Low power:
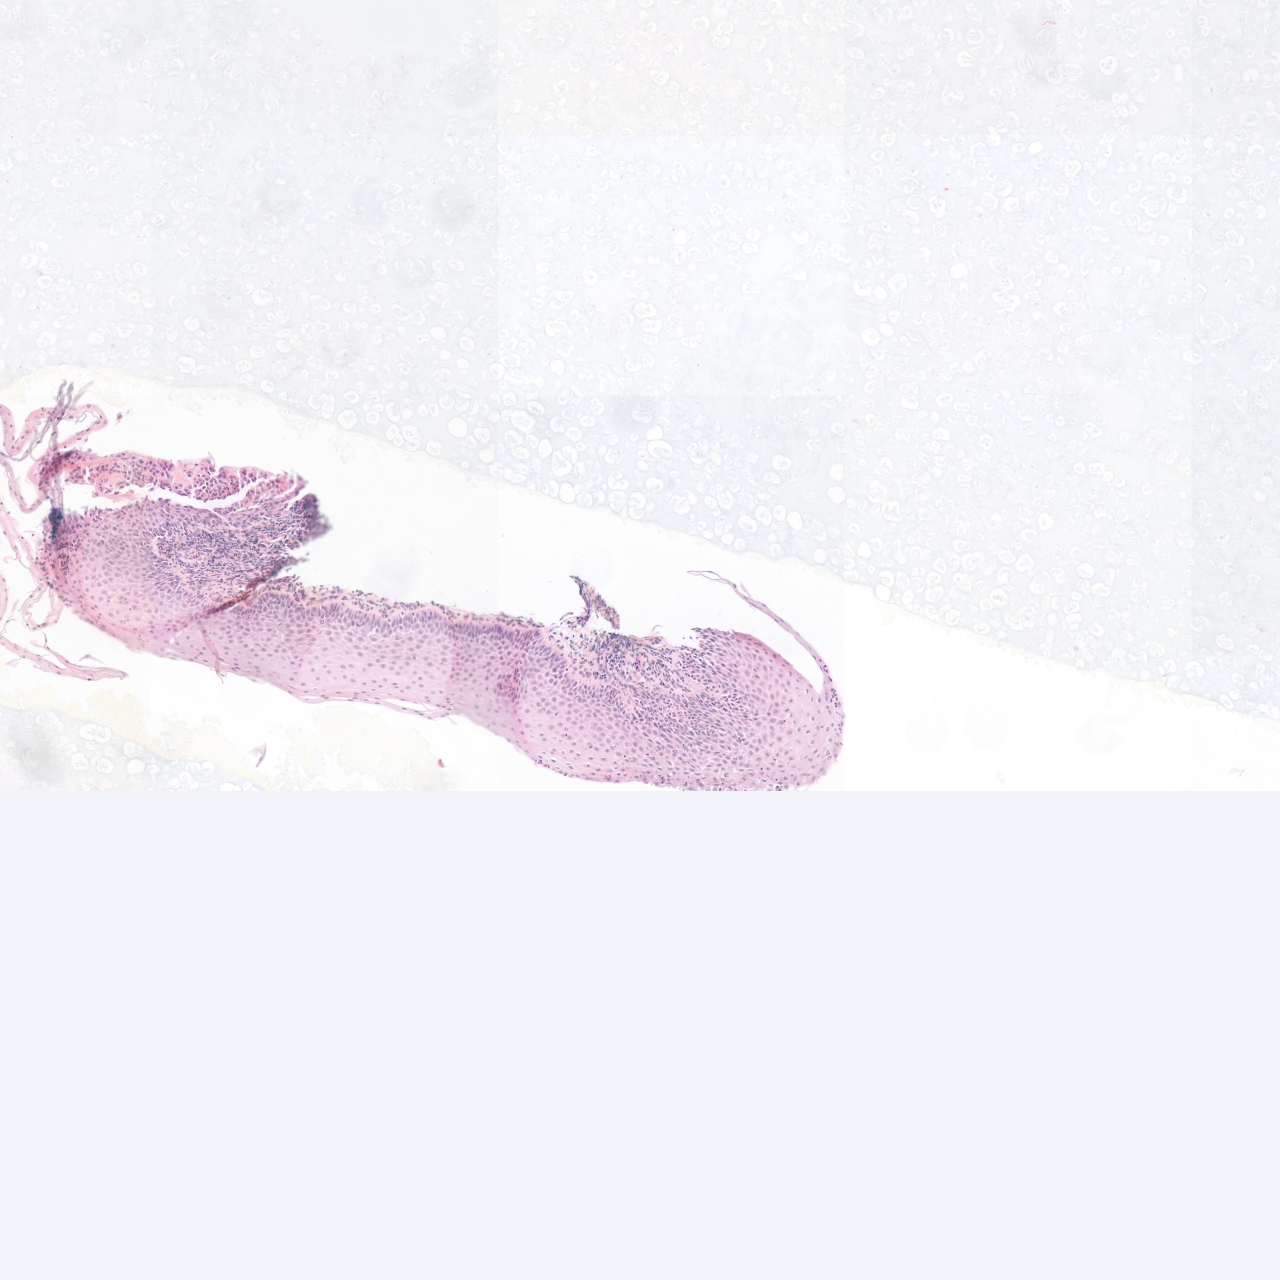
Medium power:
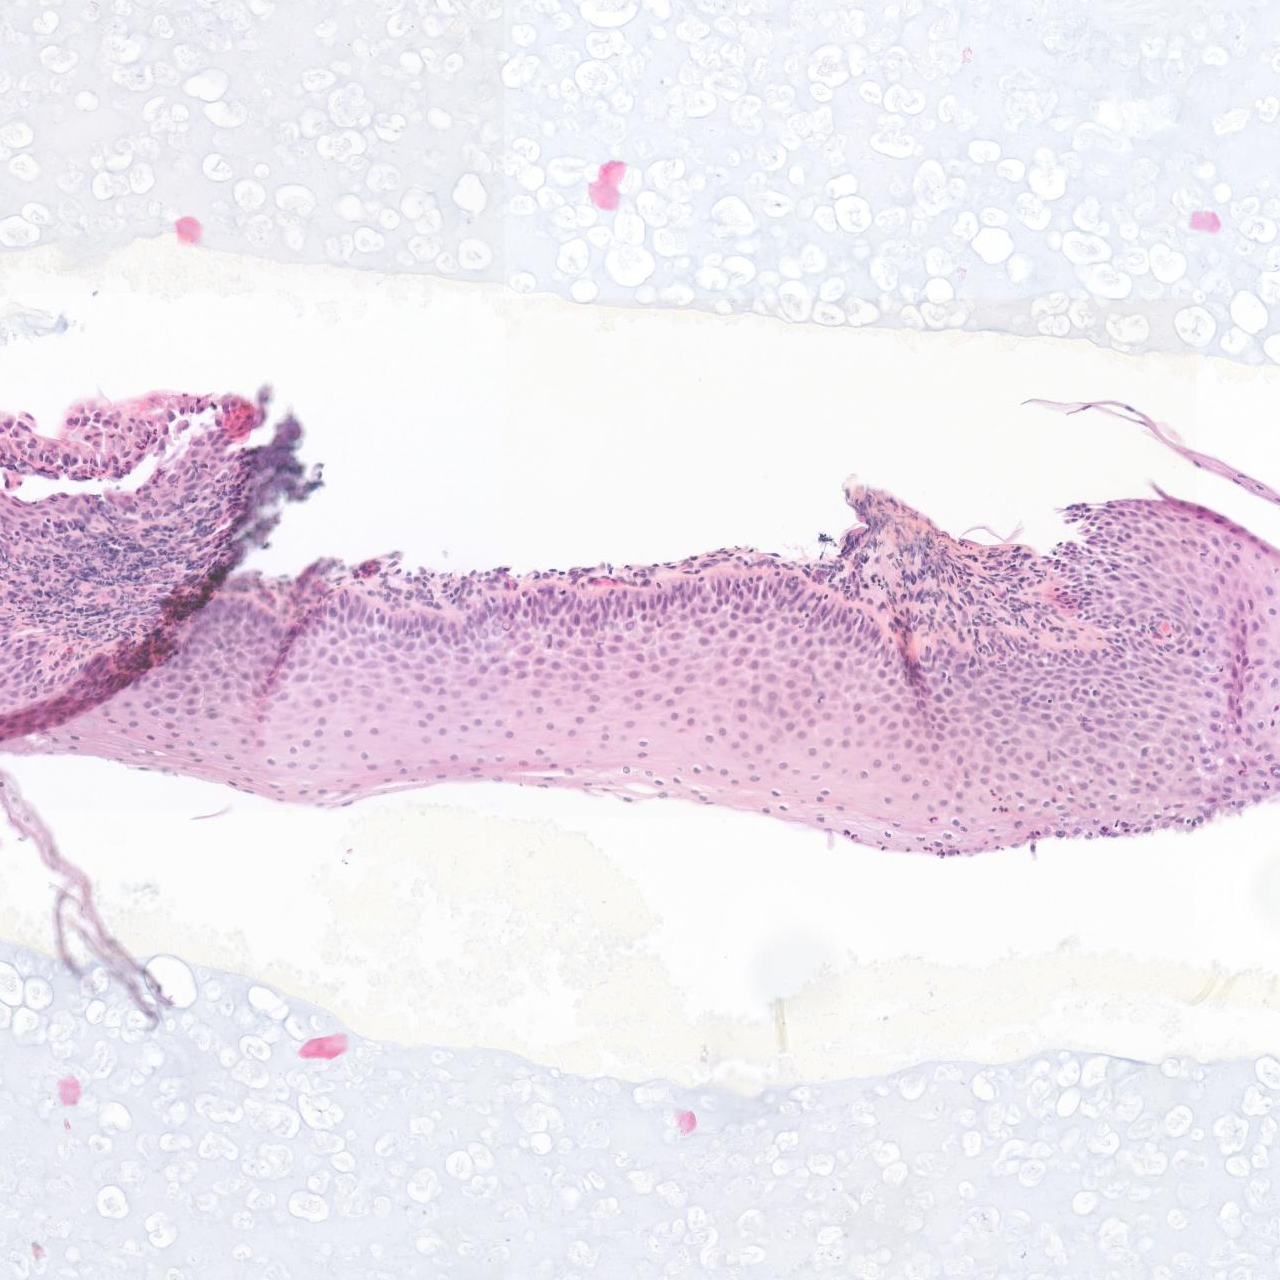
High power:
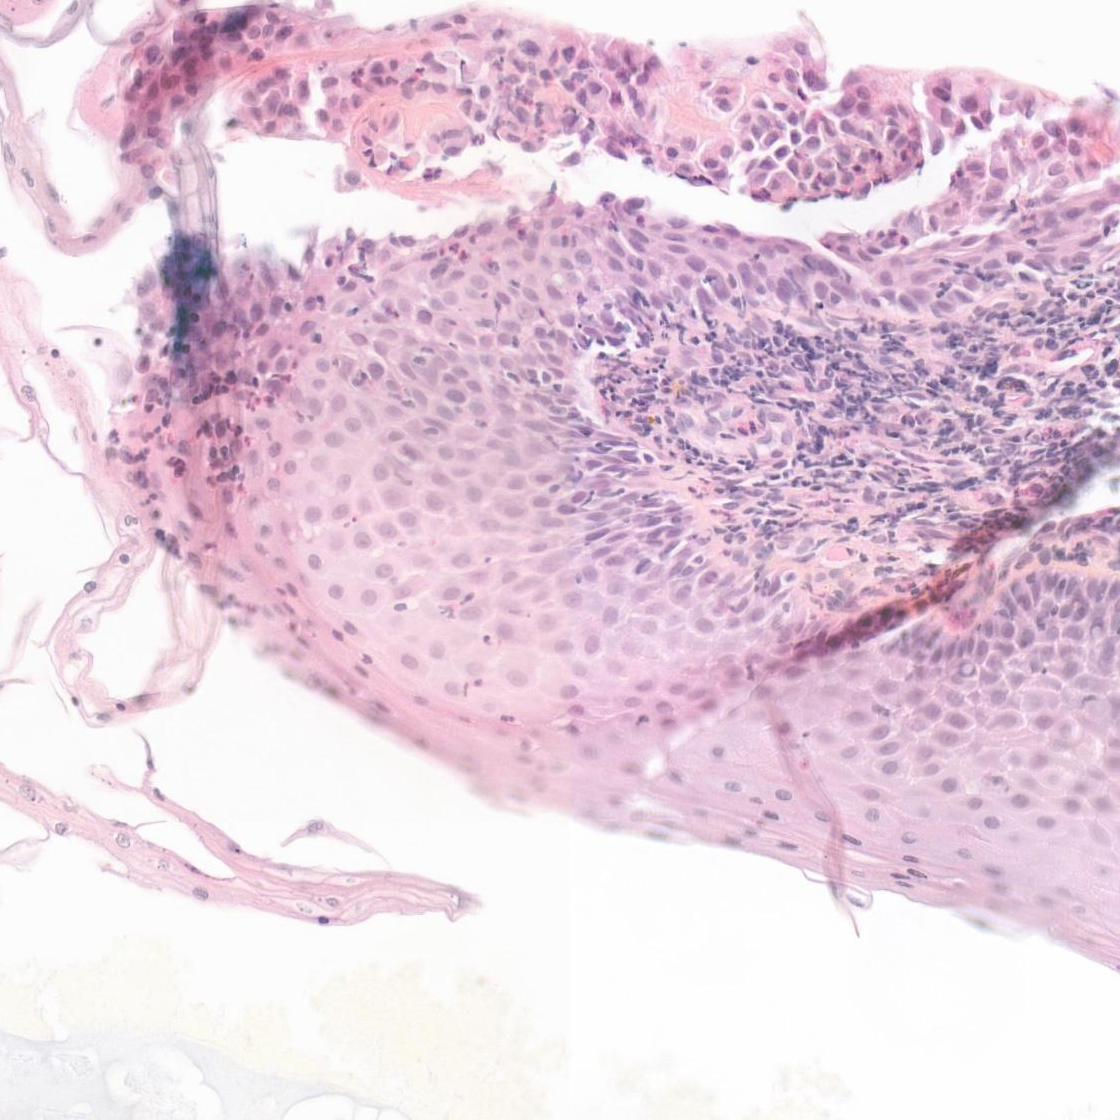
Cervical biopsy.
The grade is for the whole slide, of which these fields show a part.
Most severe finding on the slide: benign.